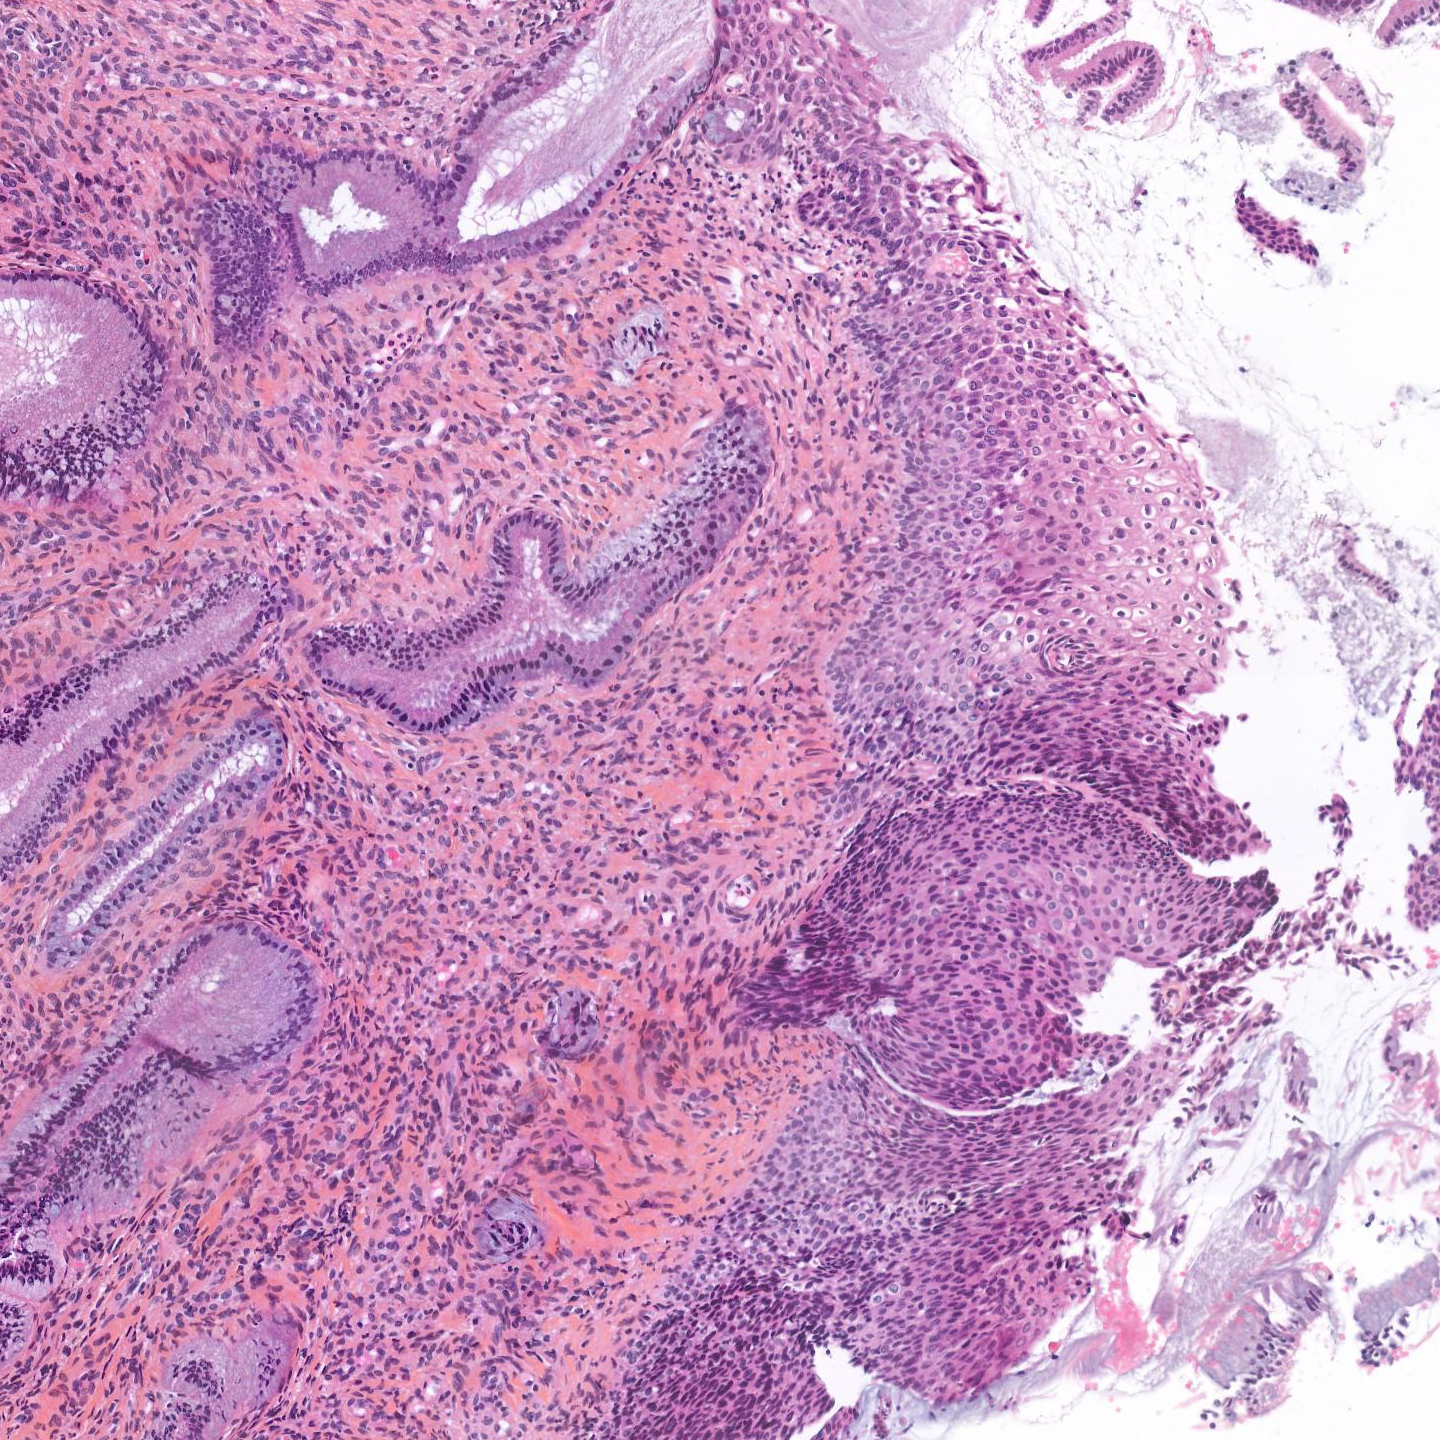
Biopsy of the uterine cervix.
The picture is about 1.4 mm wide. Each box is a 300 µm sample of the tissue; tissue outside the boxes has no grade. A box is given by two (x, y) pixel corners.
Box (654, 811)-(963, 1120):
HSIL (high-grade squamous intraepithelial lesion).